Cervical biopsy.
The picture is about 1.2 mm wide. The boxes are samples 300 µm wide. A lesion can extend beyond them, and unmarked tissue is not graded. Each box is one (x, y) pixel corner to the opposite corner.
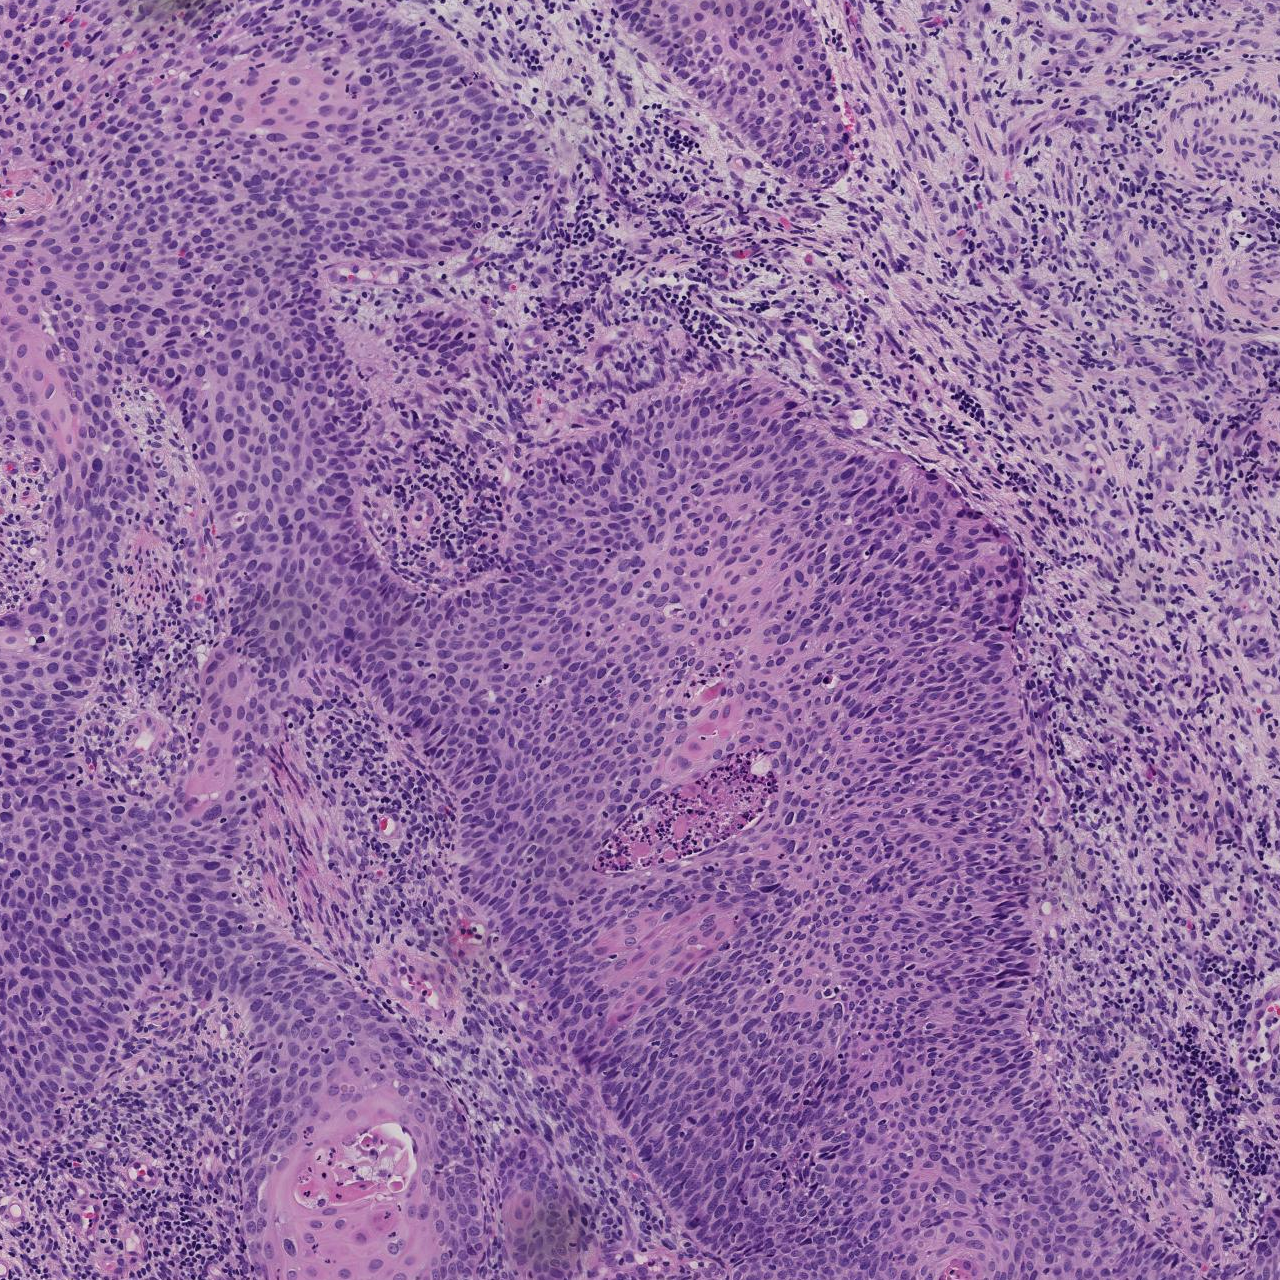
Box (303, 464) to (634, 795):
Invasive cancer (squamous carcinoma).
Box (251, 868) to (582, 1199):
Invasive cancer (squamous carcinoma).
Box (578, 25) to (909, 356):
Invasive cancer (squamous carcinoma).
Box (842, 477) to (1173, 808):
Invasive cancer (squamous carcinoma).